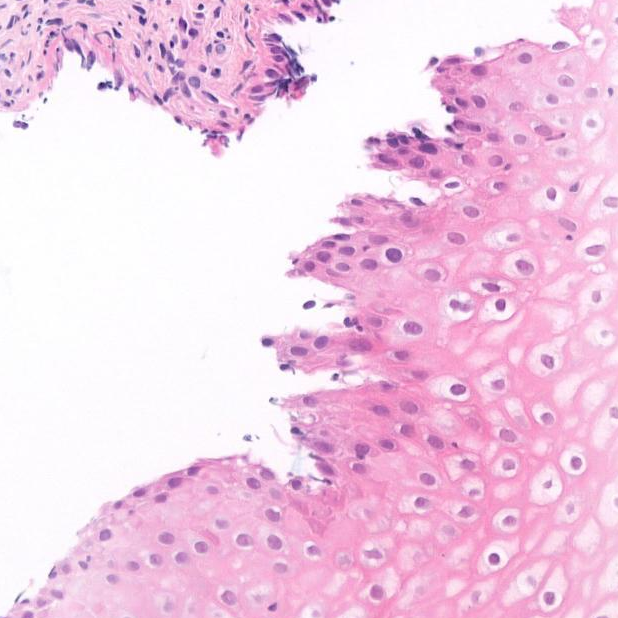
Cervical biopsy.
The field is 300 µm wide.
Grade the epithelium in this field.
LSIL (low-grade squamous intraepithelial lesion).